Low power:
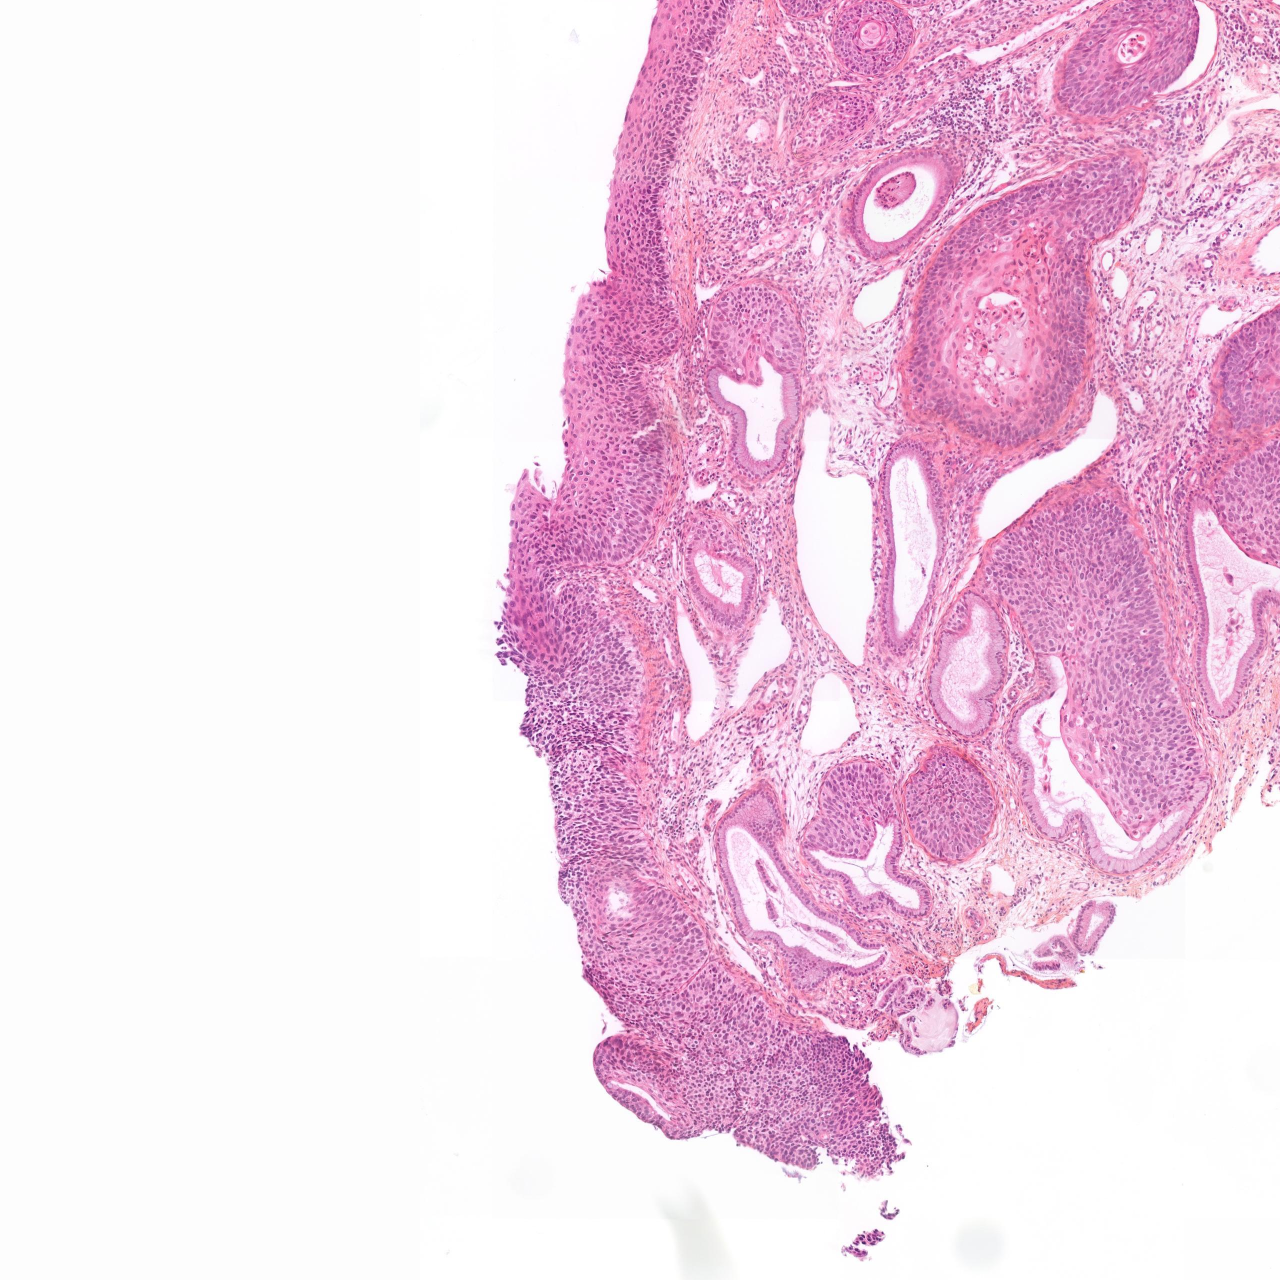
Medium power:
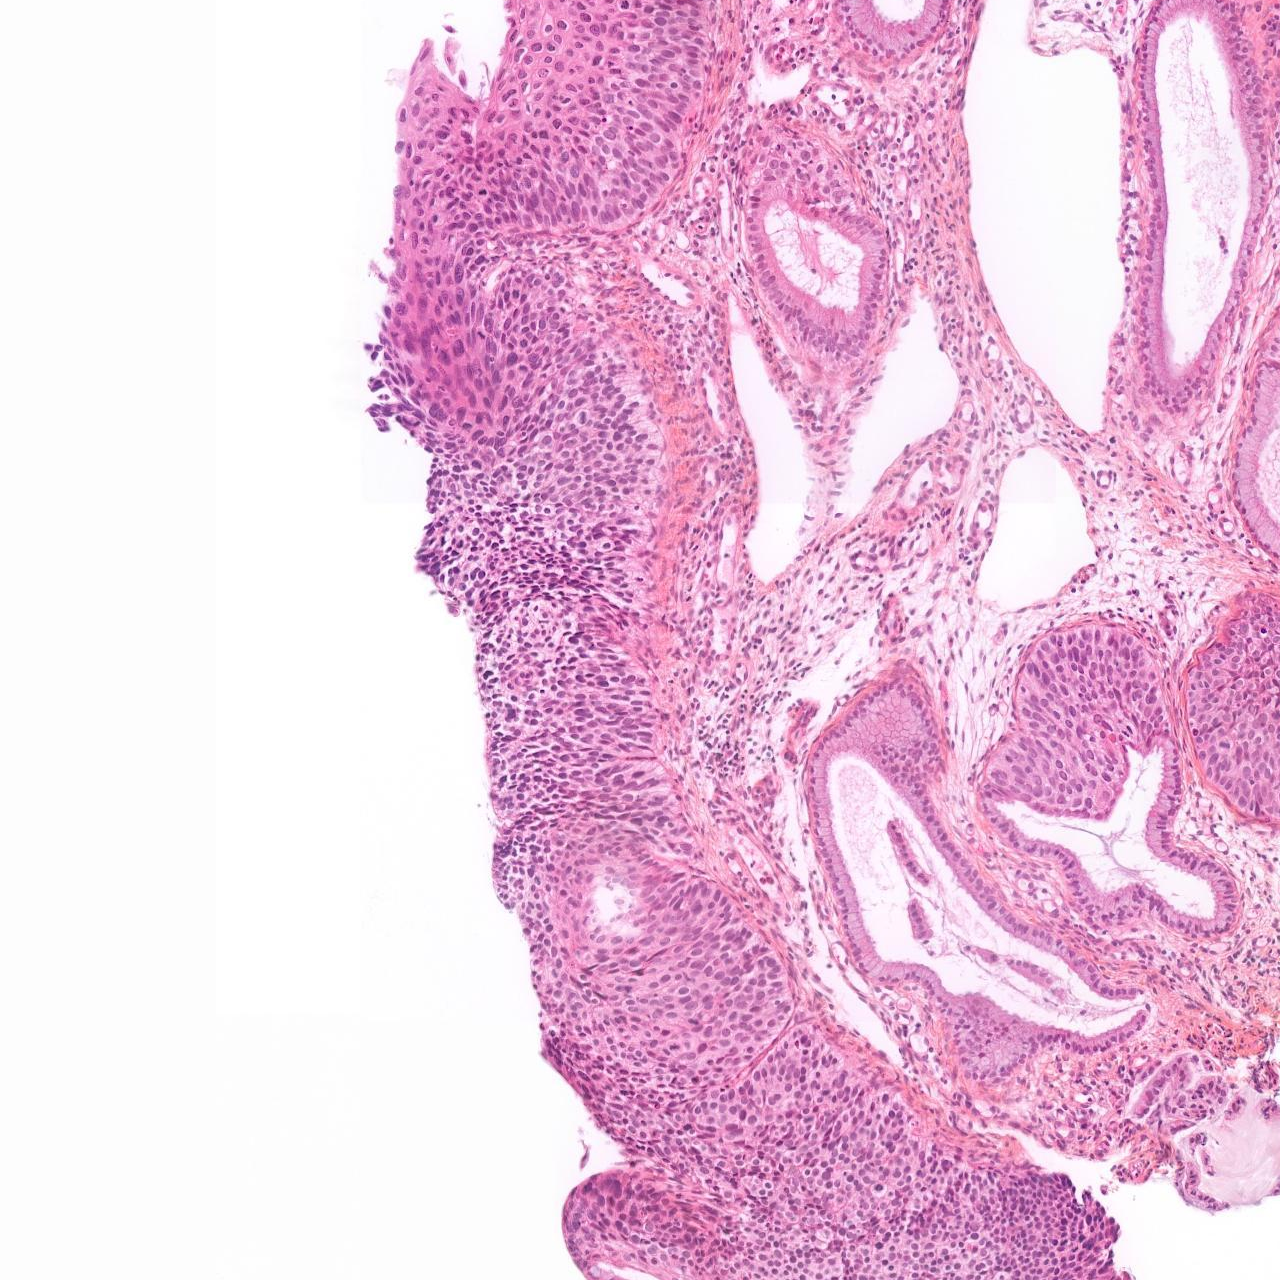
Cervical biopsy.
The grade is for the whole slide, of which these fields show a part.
Slide grade: high-grade squamous intraepithelial lesion.